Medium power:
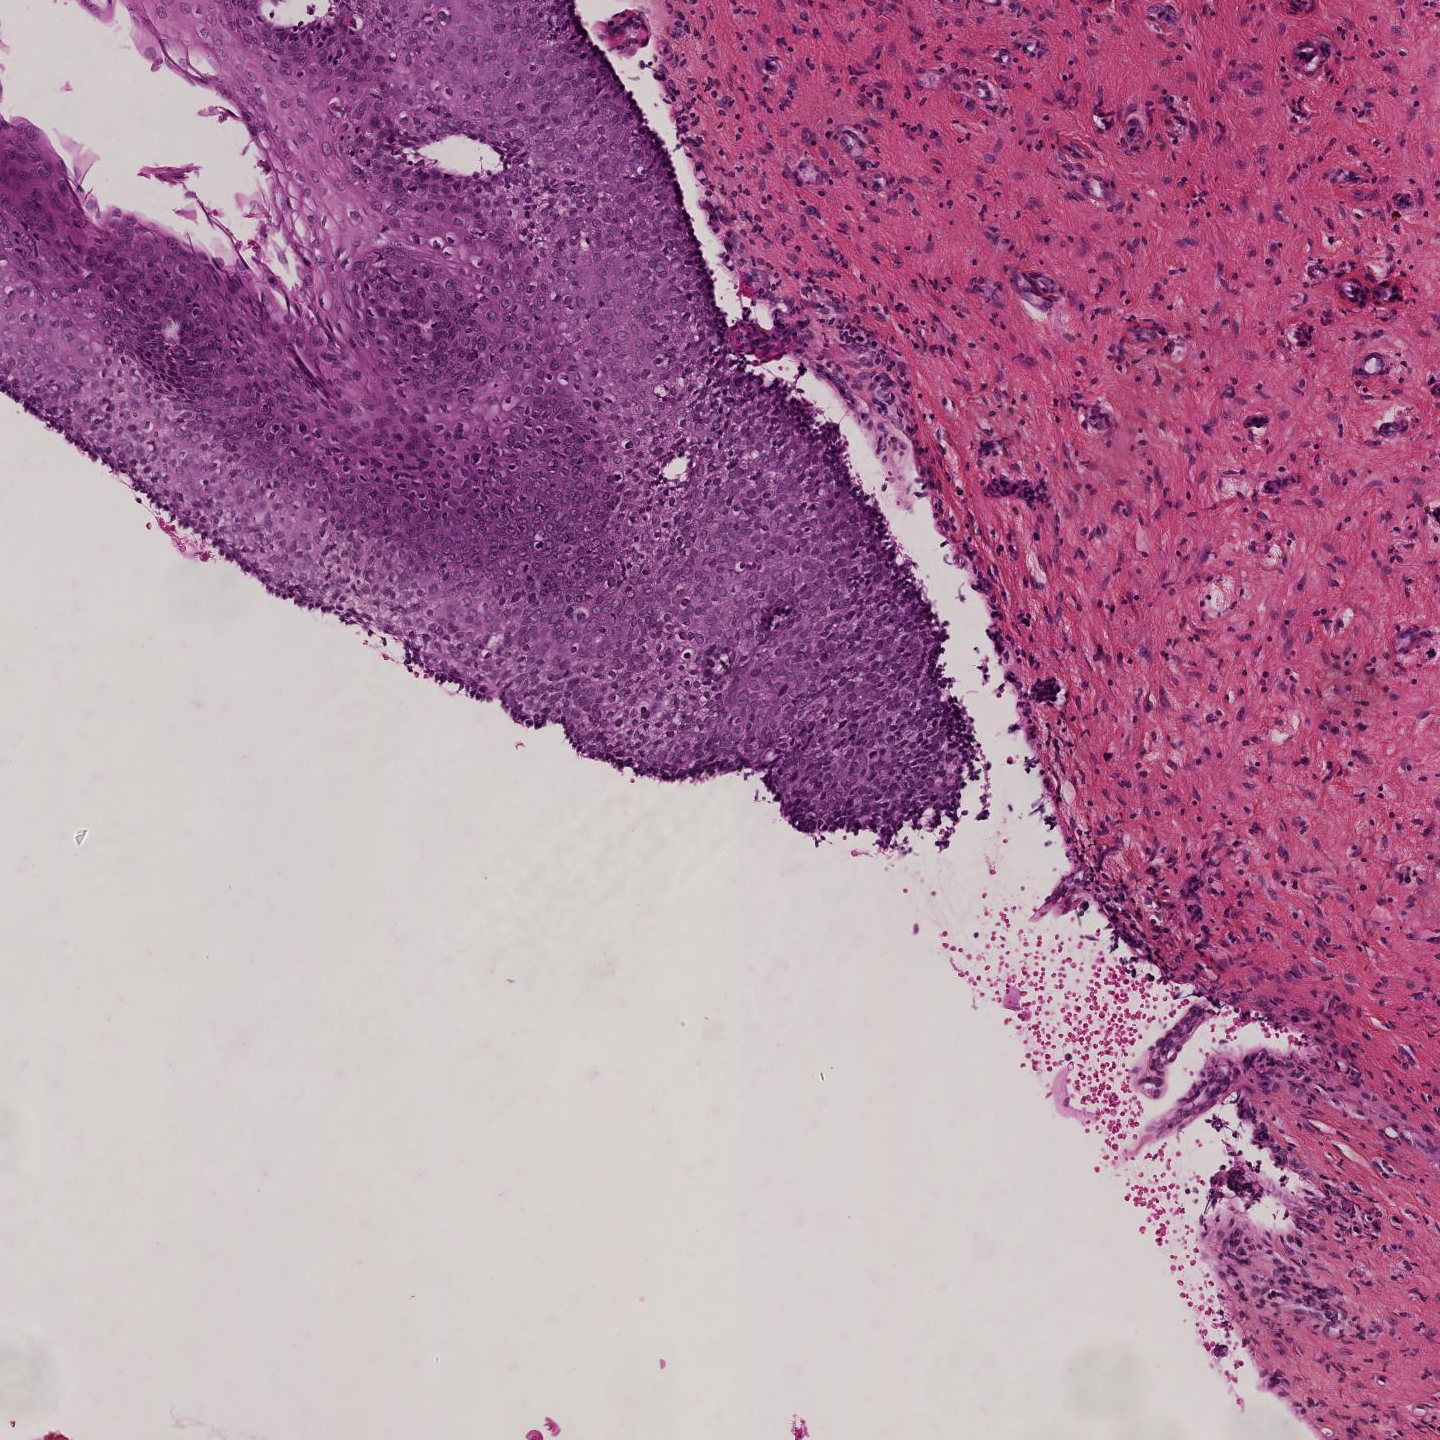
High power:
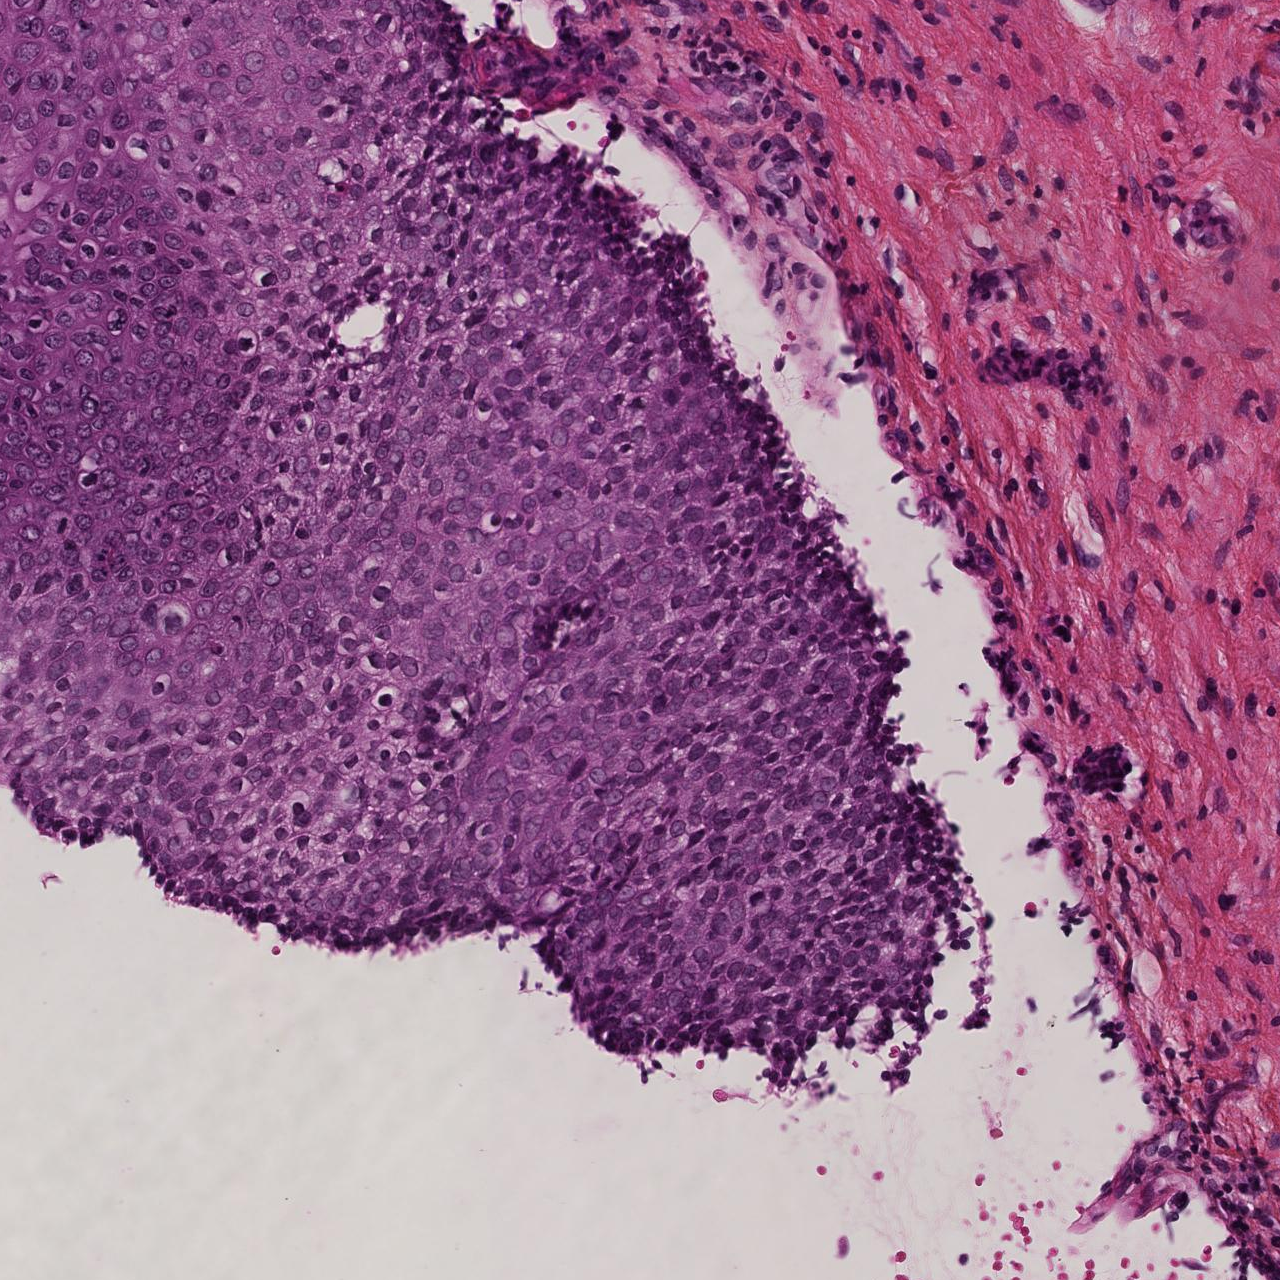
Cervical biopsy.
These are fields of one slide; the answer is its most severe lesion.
HSIL (high-grade squamous intraepithelial lesion).